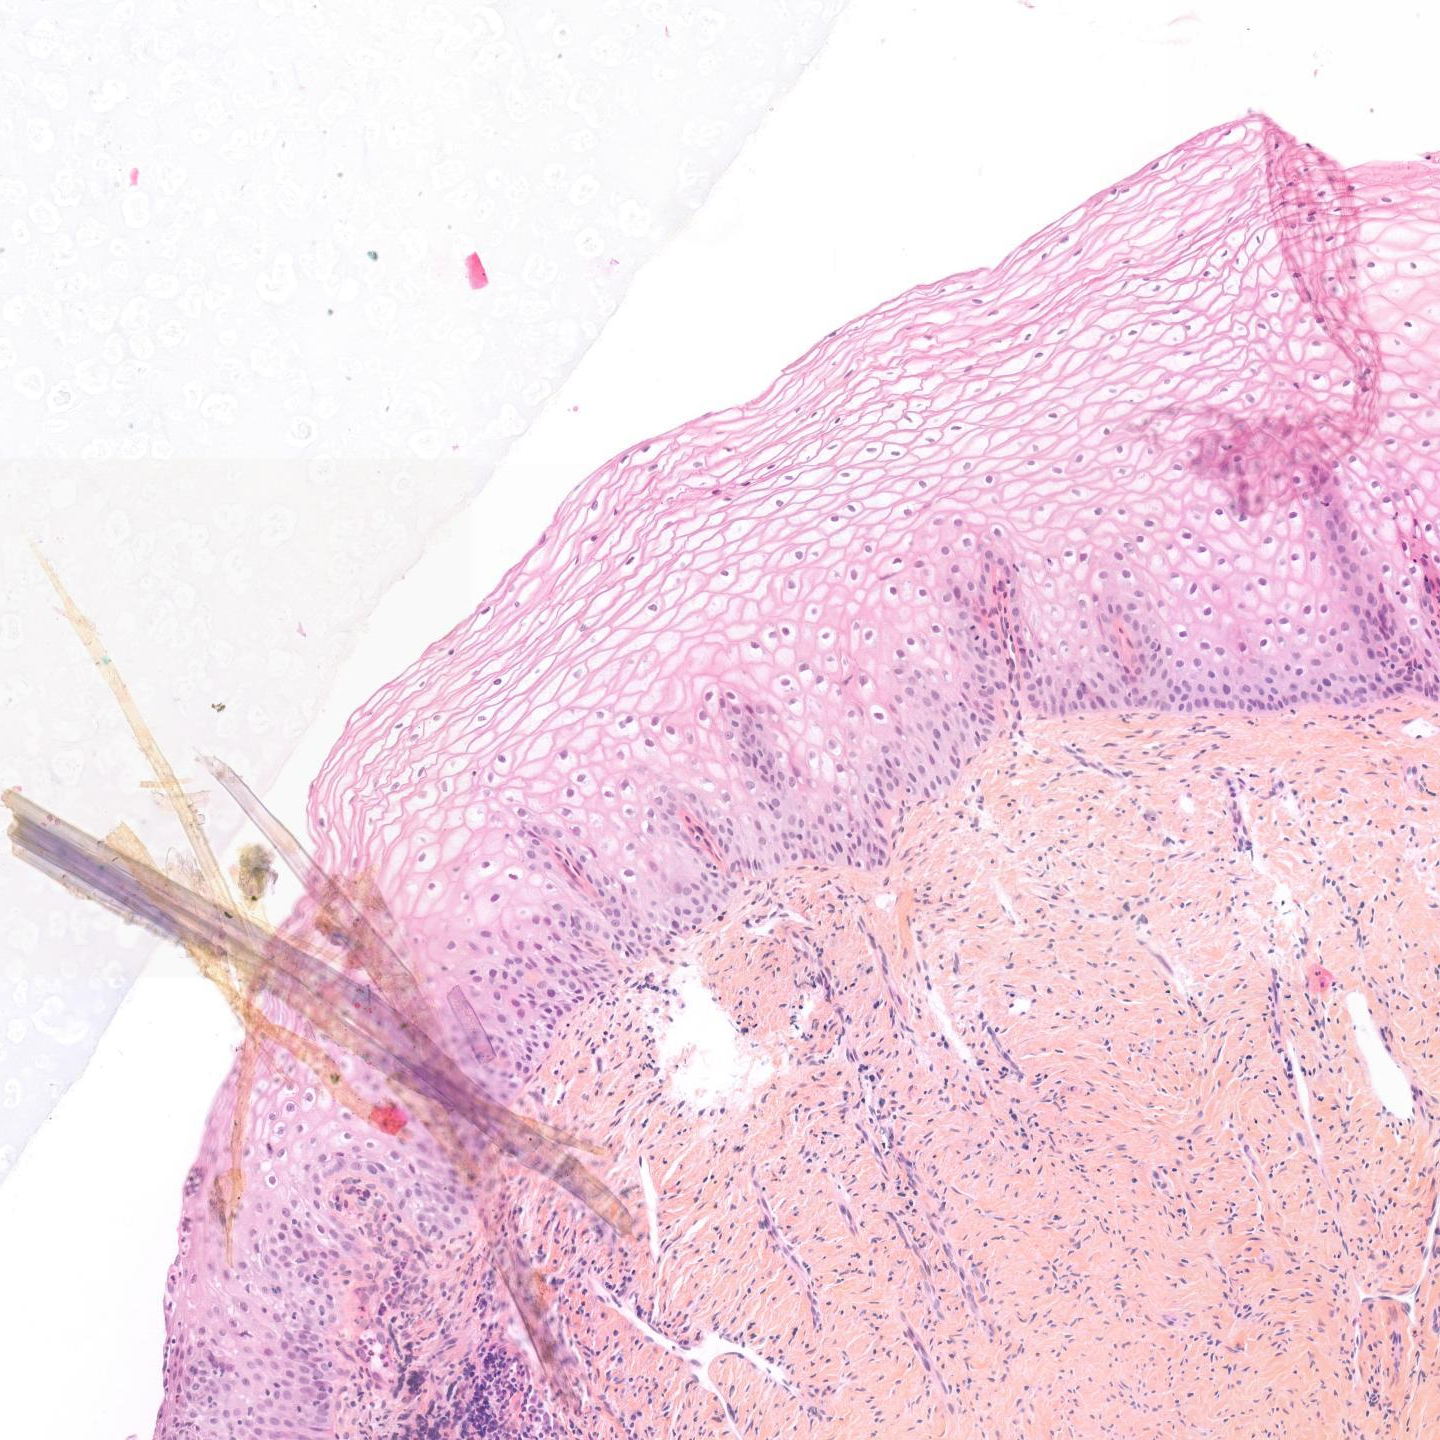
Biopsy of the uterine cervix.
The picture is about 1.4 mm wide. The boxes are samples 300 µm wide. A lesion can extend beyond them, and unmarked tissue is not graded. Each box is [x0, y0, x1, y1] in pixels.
Benign (normal or subnormal): [1061, 565, 1371, 874]; [589, 725, 899, 1034]; [277, 1117, 587, 1426]